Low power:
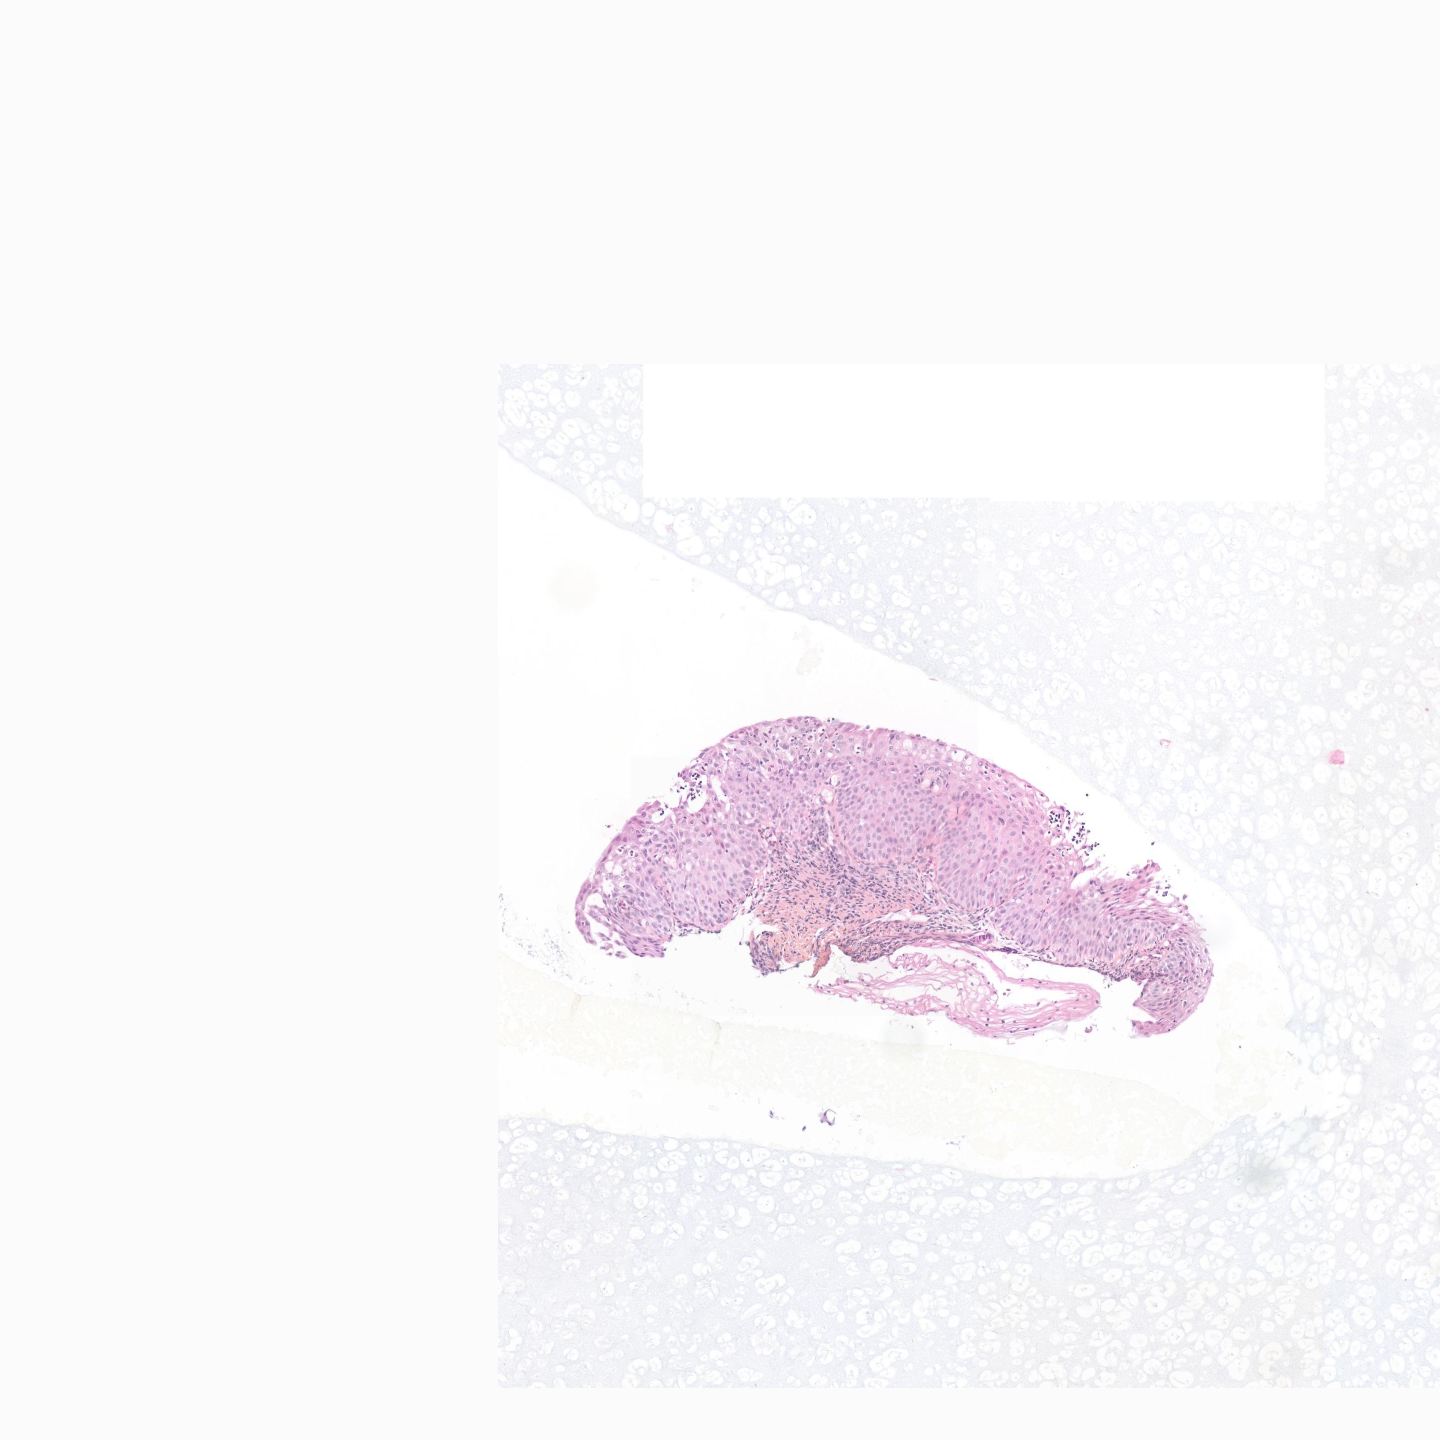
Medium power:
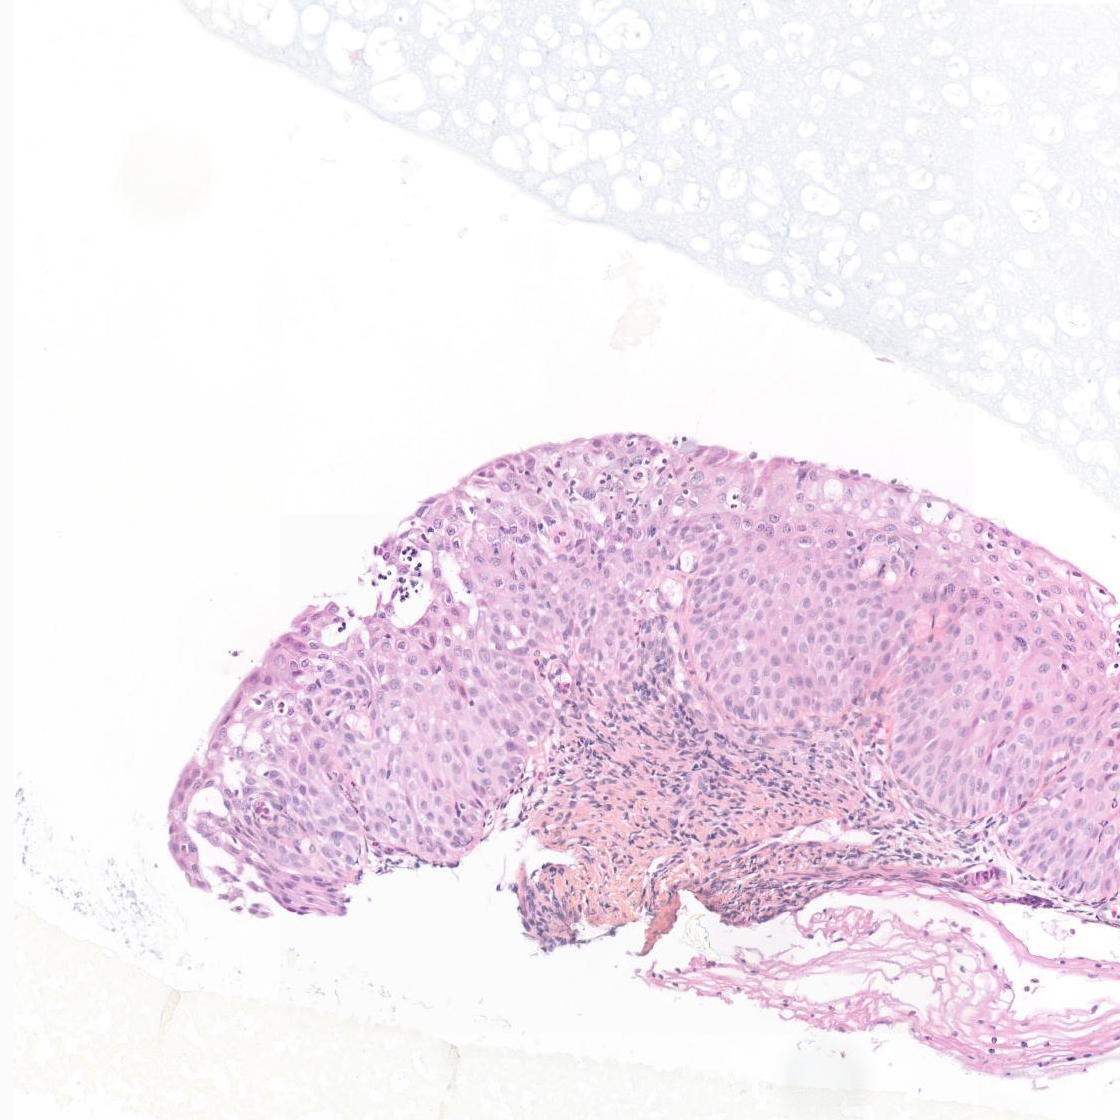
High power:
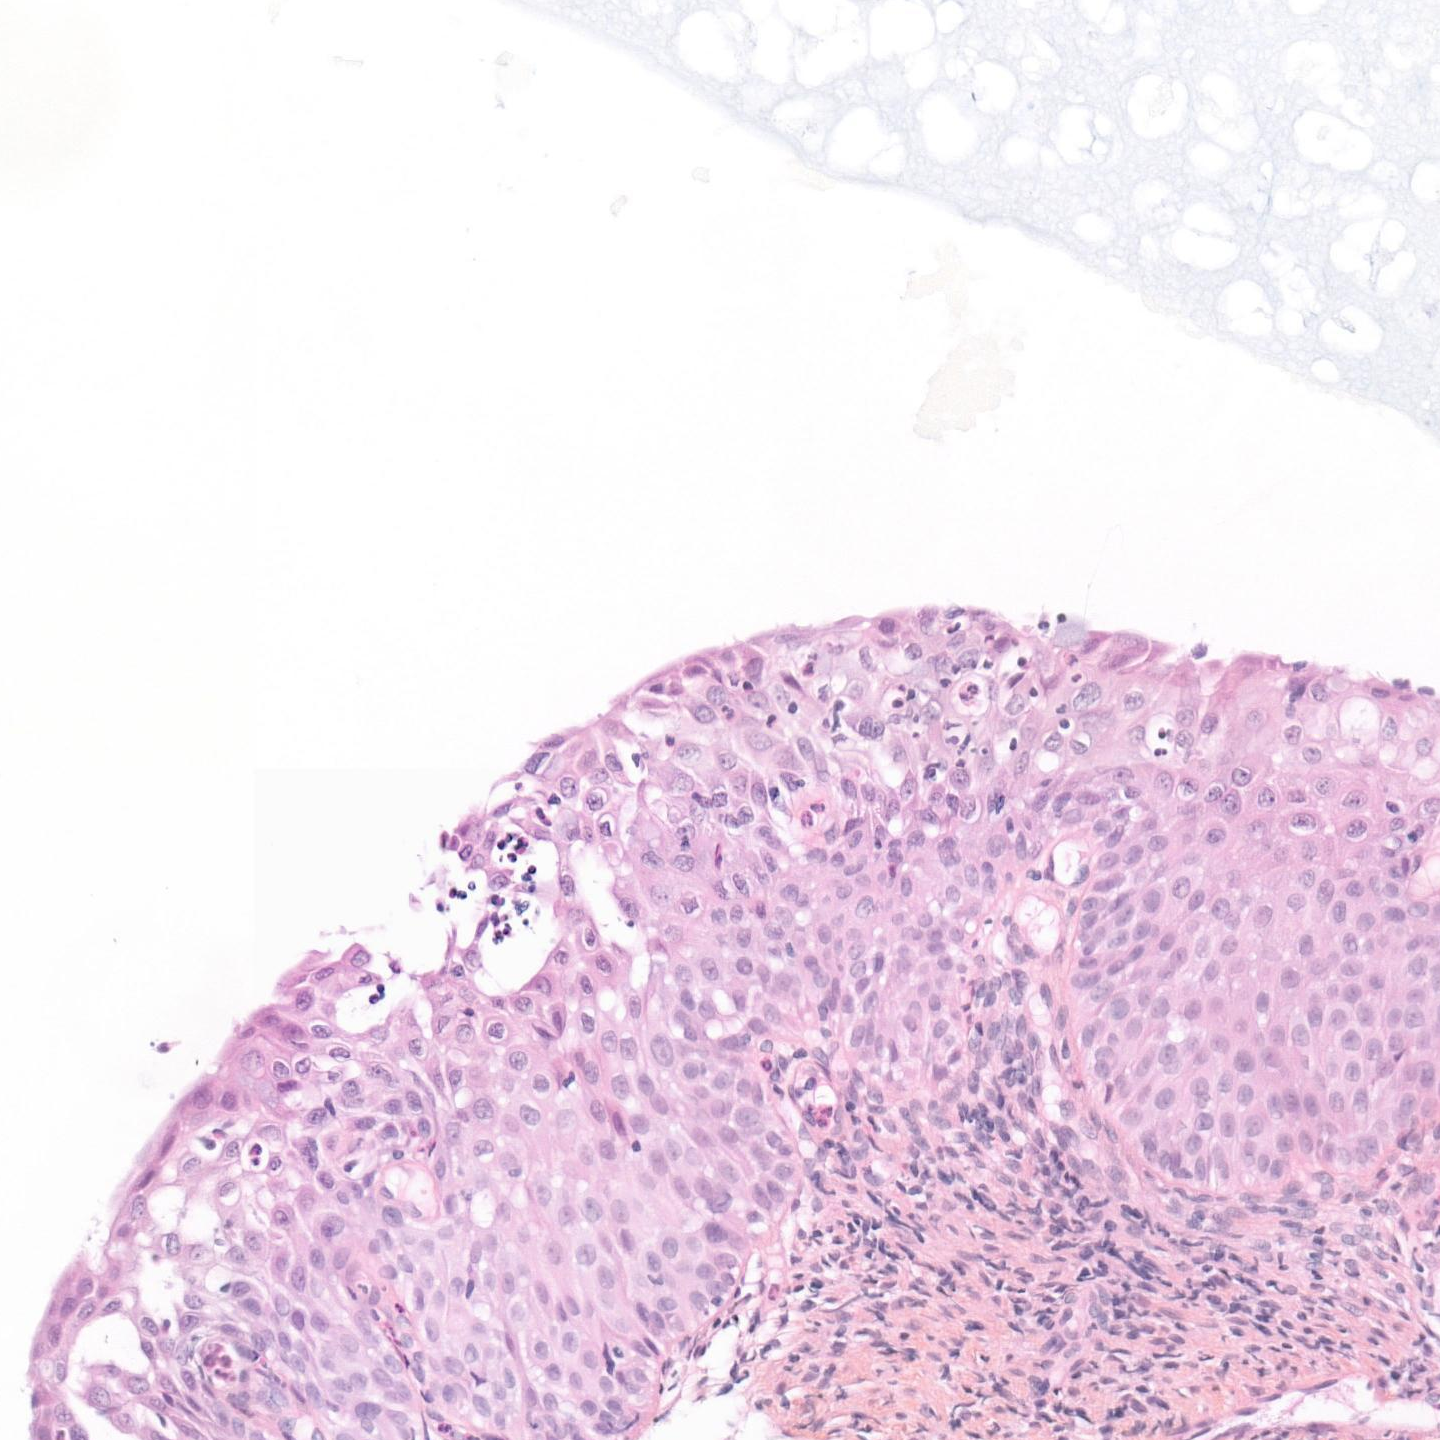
Biopsy of the uterine cervix.
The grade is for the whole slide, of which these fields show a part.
Most severe finding on the slide: LSIL (low-grade squamous intraepithelial lesion).